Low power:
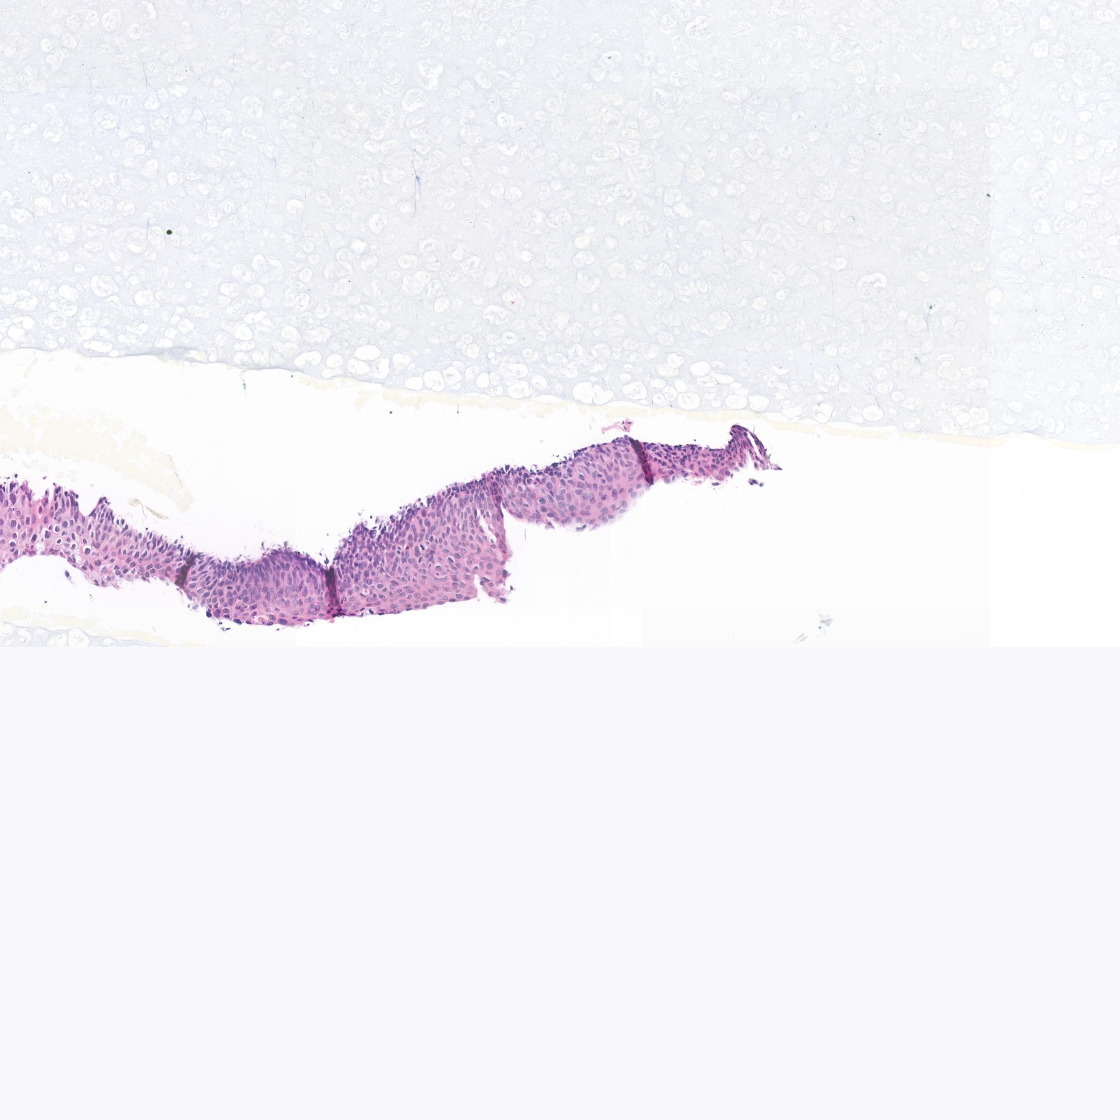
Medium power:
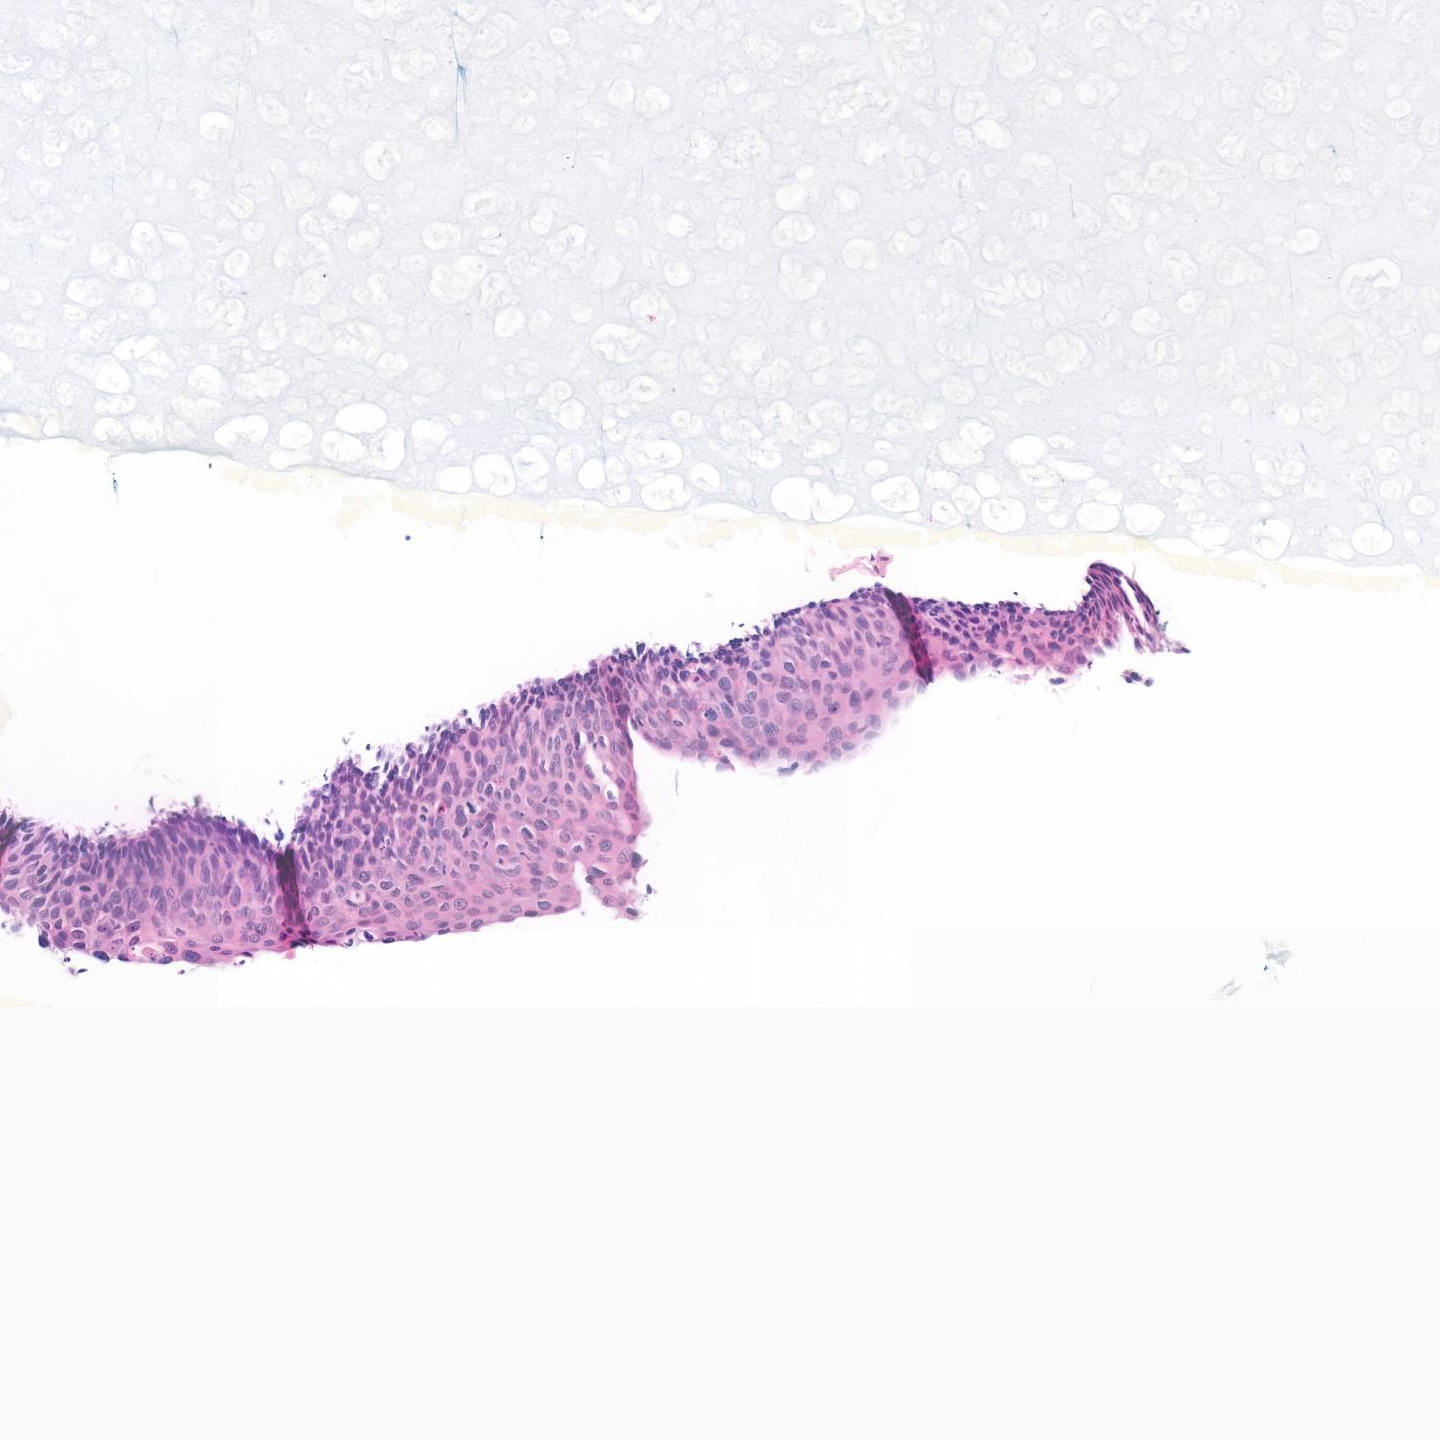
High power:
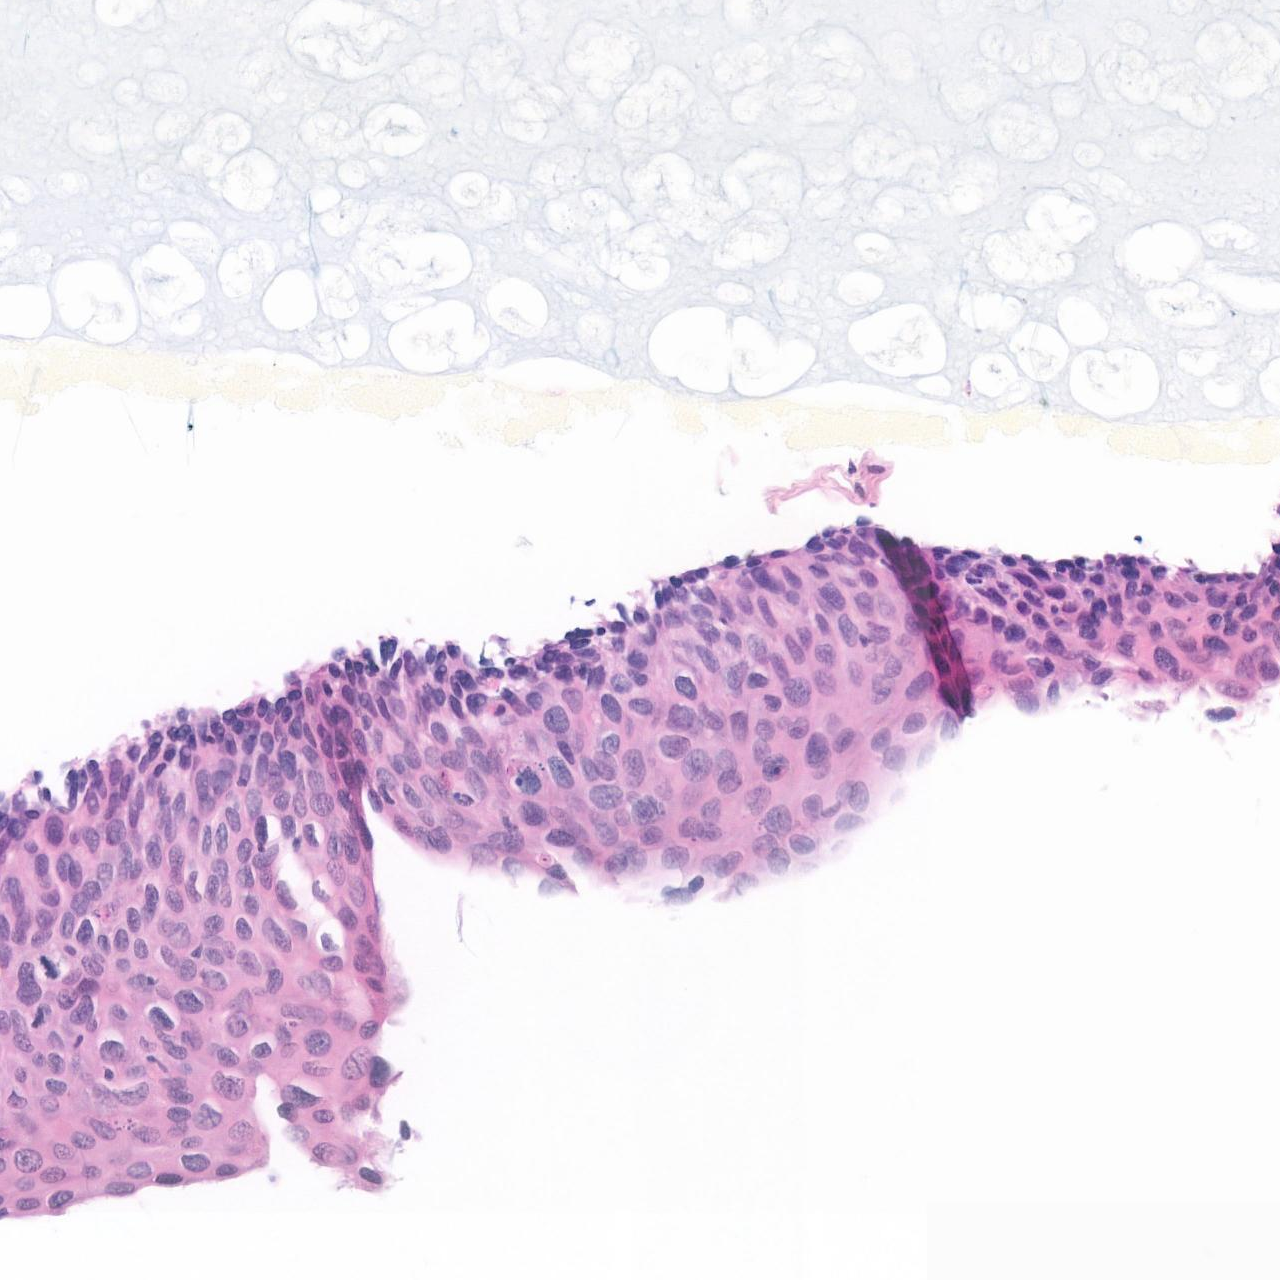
Biopsy of the uterine cervix.
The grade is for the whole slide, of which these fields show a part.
Slide grade: HSIL (high-grade squamous intraepithelial lesion).